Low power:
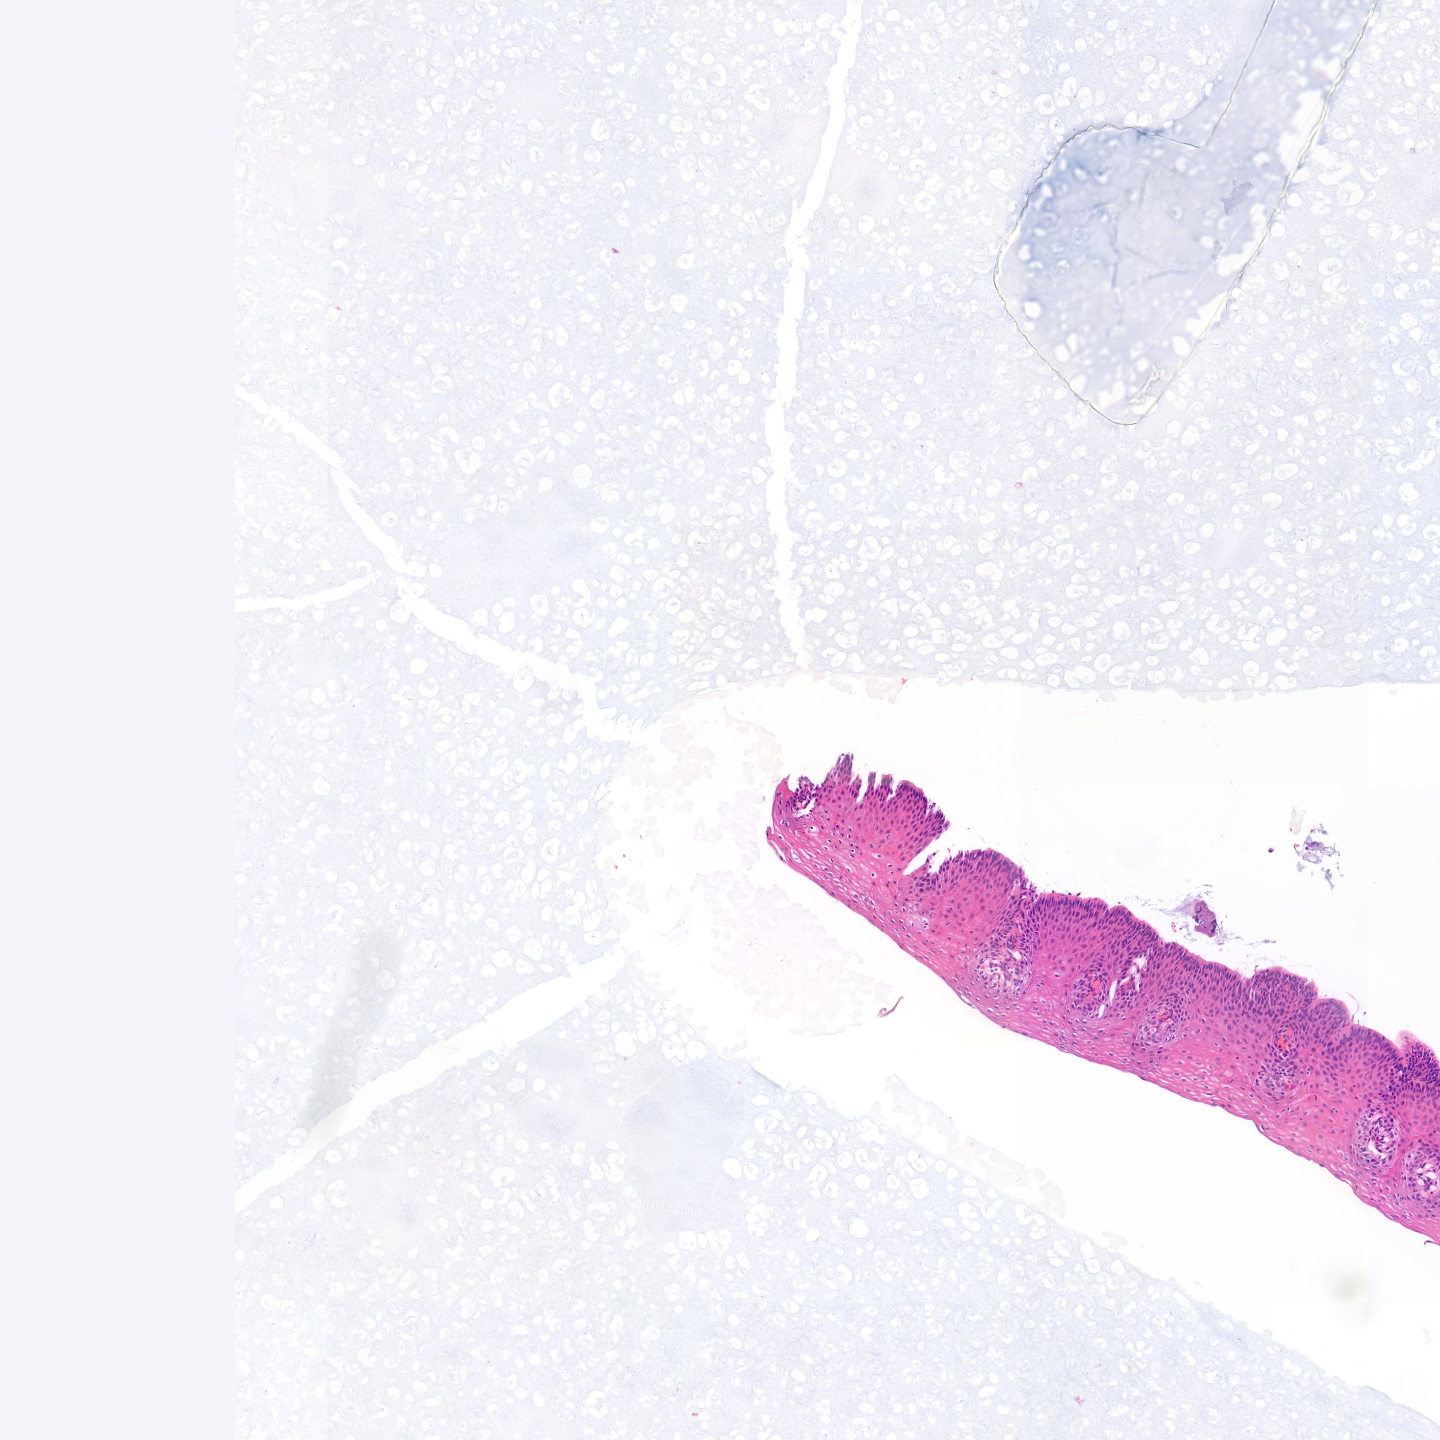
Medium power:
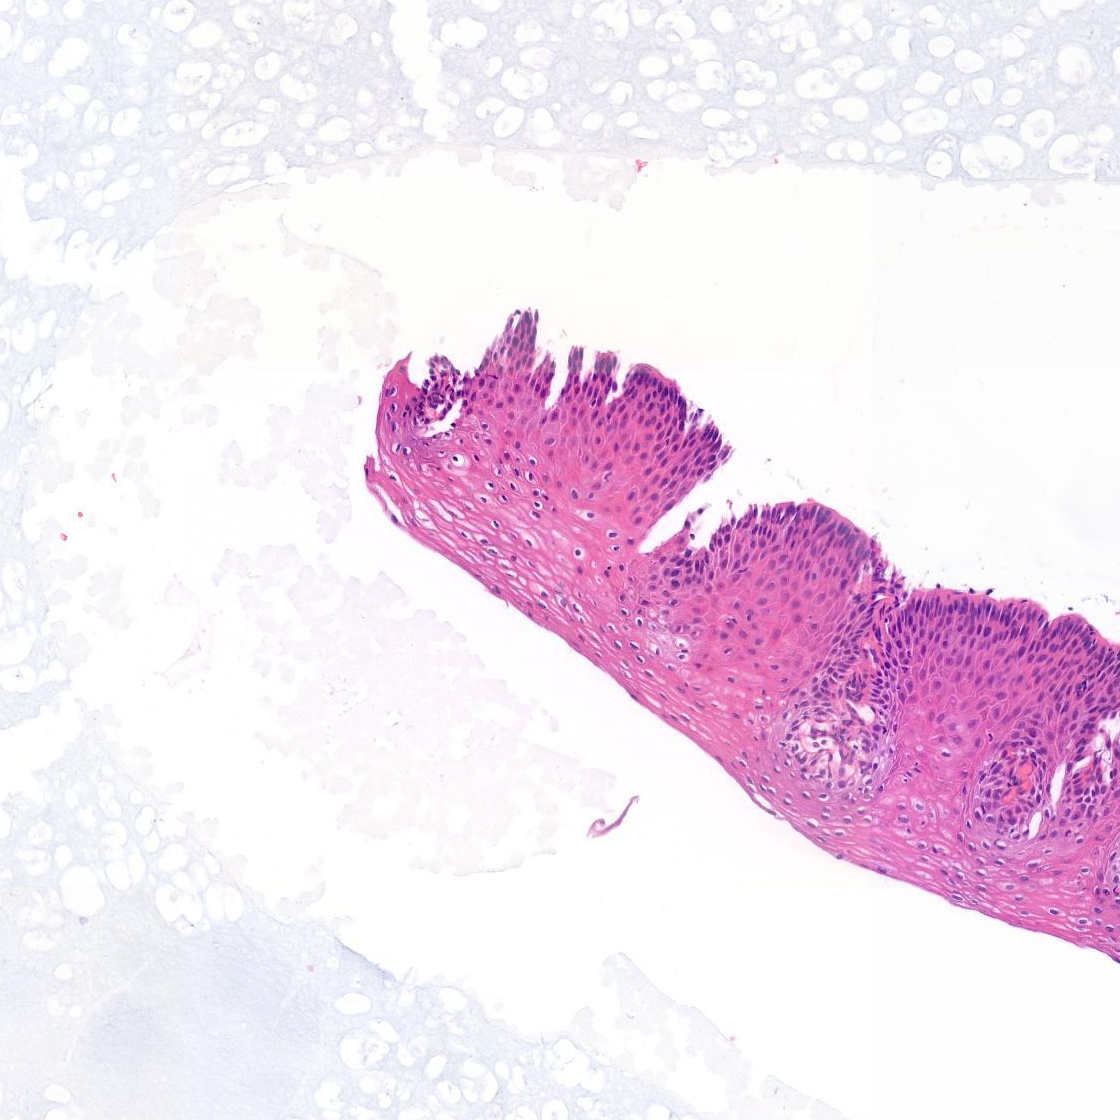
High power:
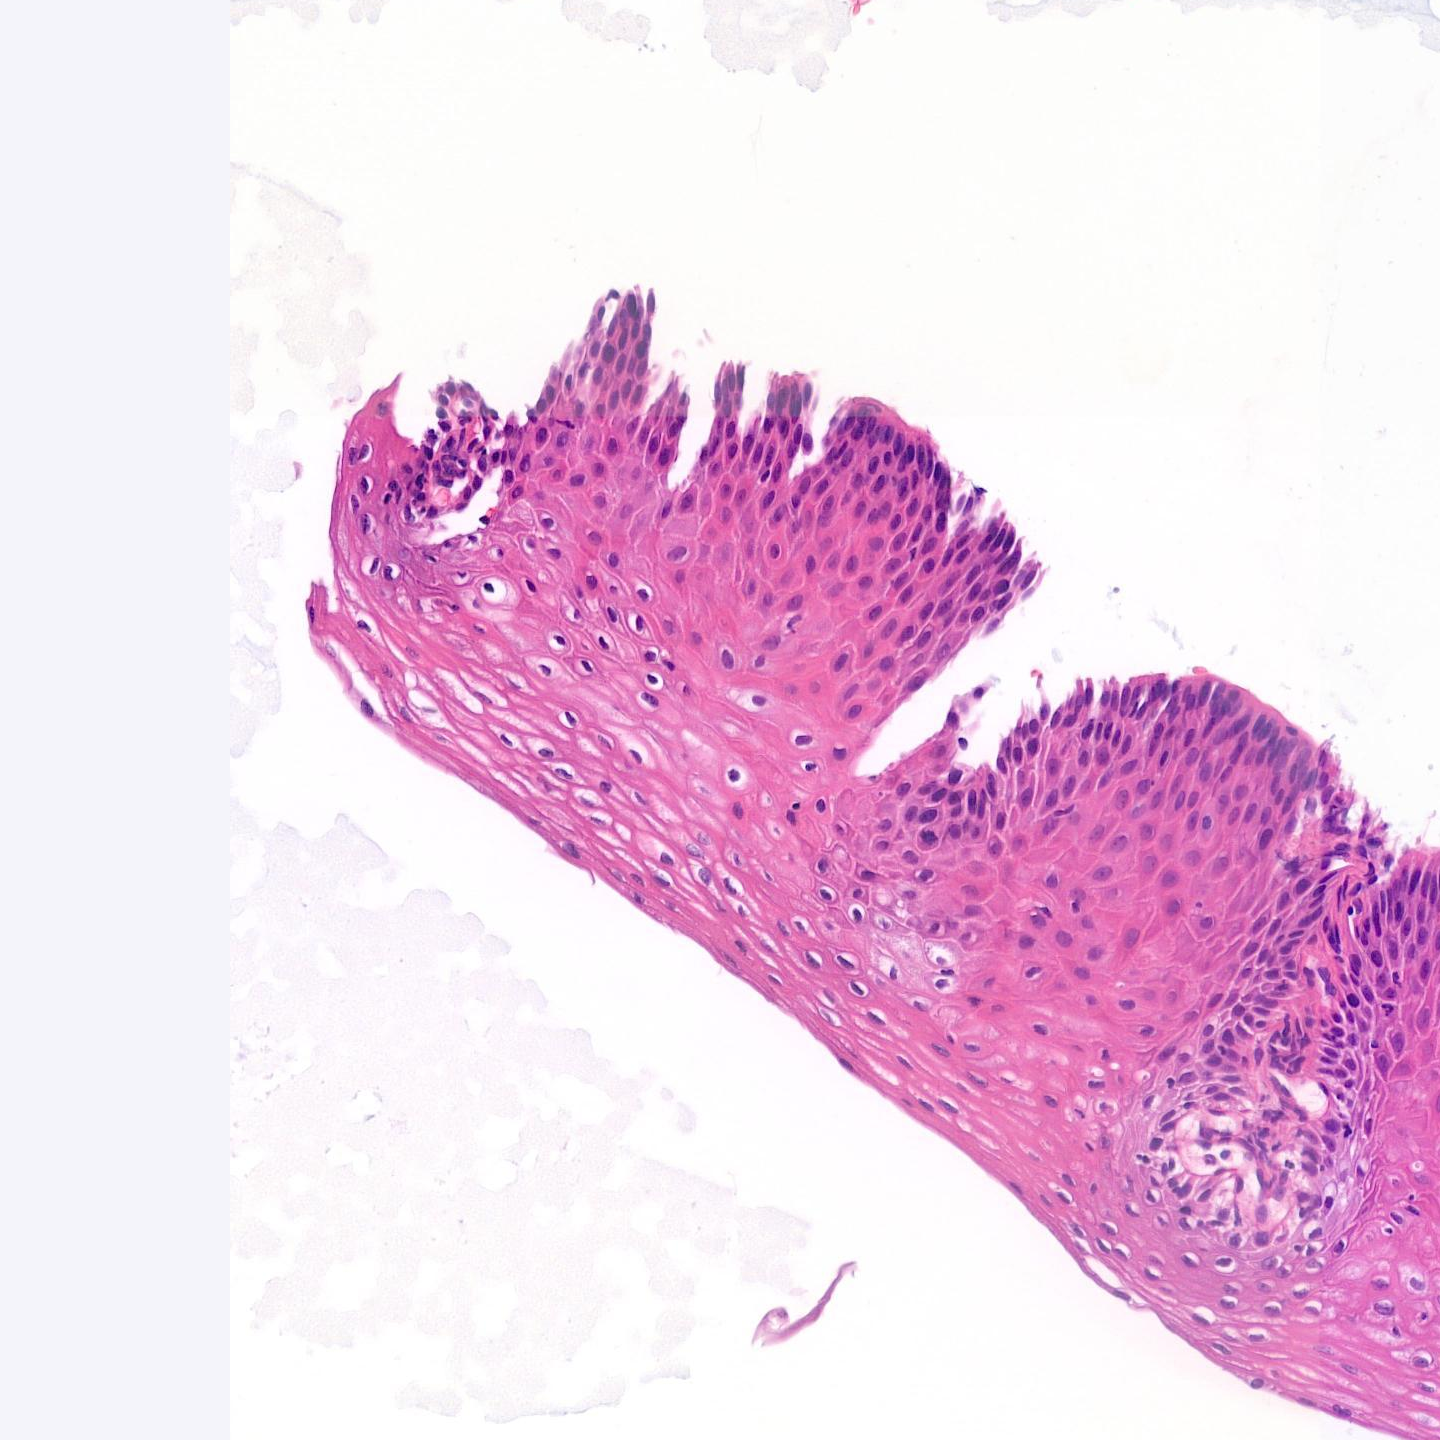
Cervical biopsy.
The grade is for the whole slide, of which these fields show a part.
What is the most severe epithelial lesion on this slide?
Slide grade: low-grade squamous intraepithelial lesion.